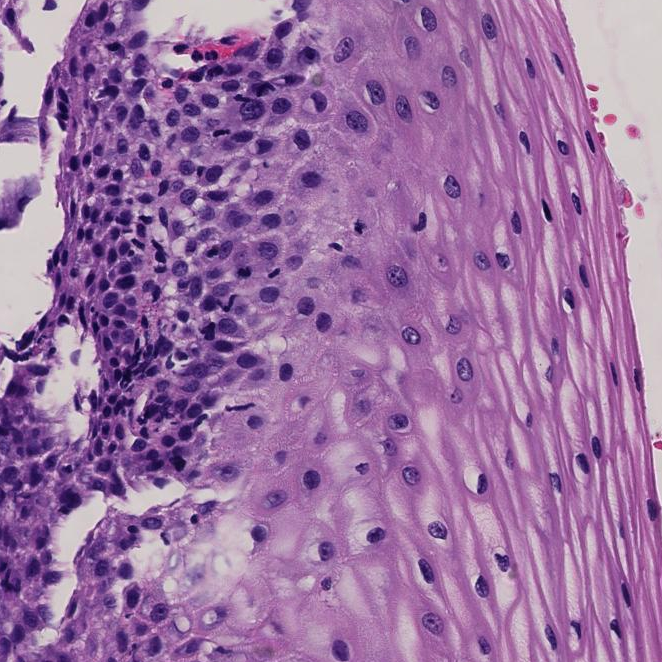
Cervical biopsy.
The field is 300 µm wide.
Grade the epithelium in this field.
Benign (normal or subnormal).